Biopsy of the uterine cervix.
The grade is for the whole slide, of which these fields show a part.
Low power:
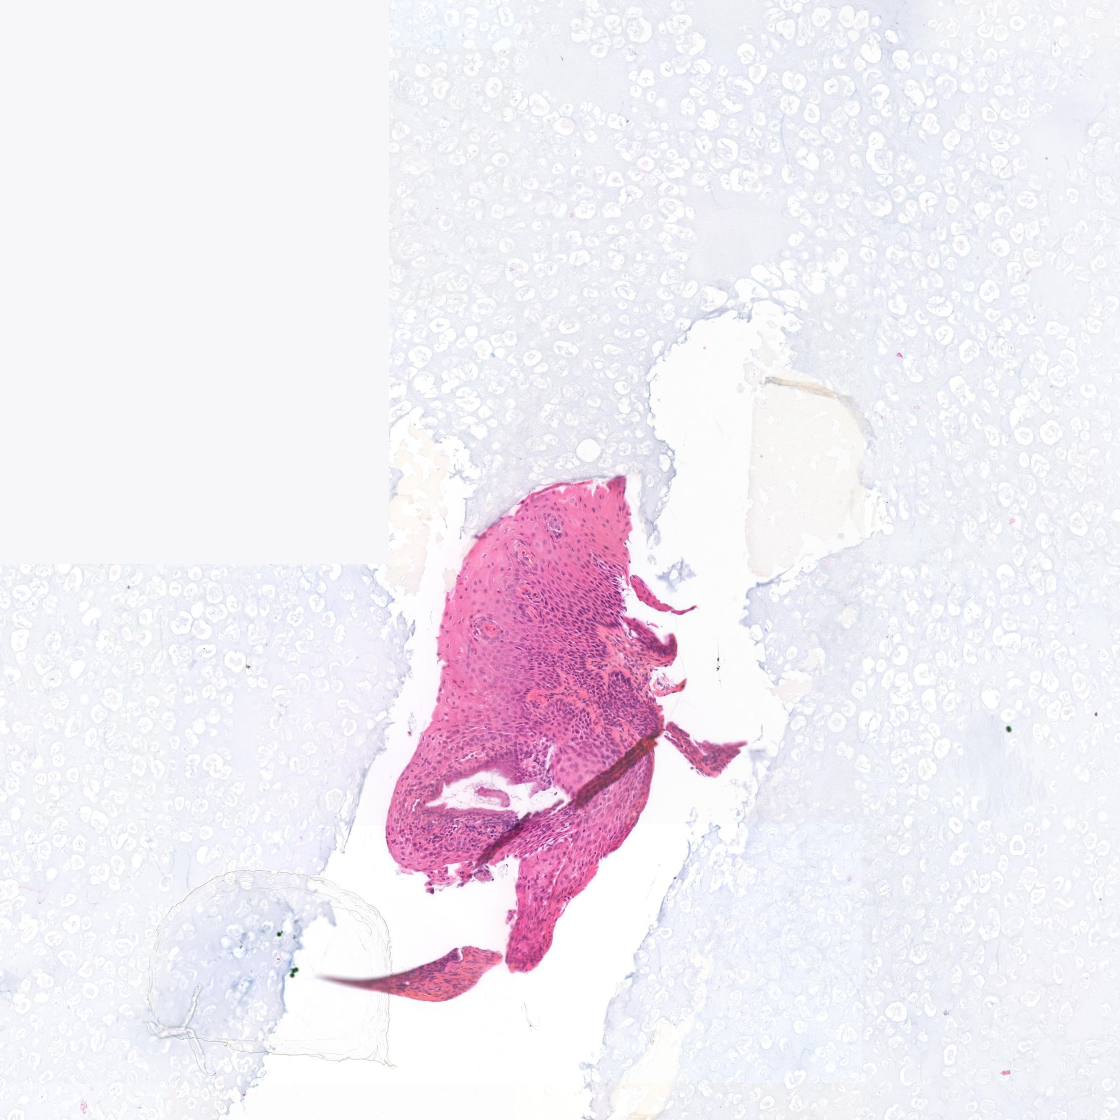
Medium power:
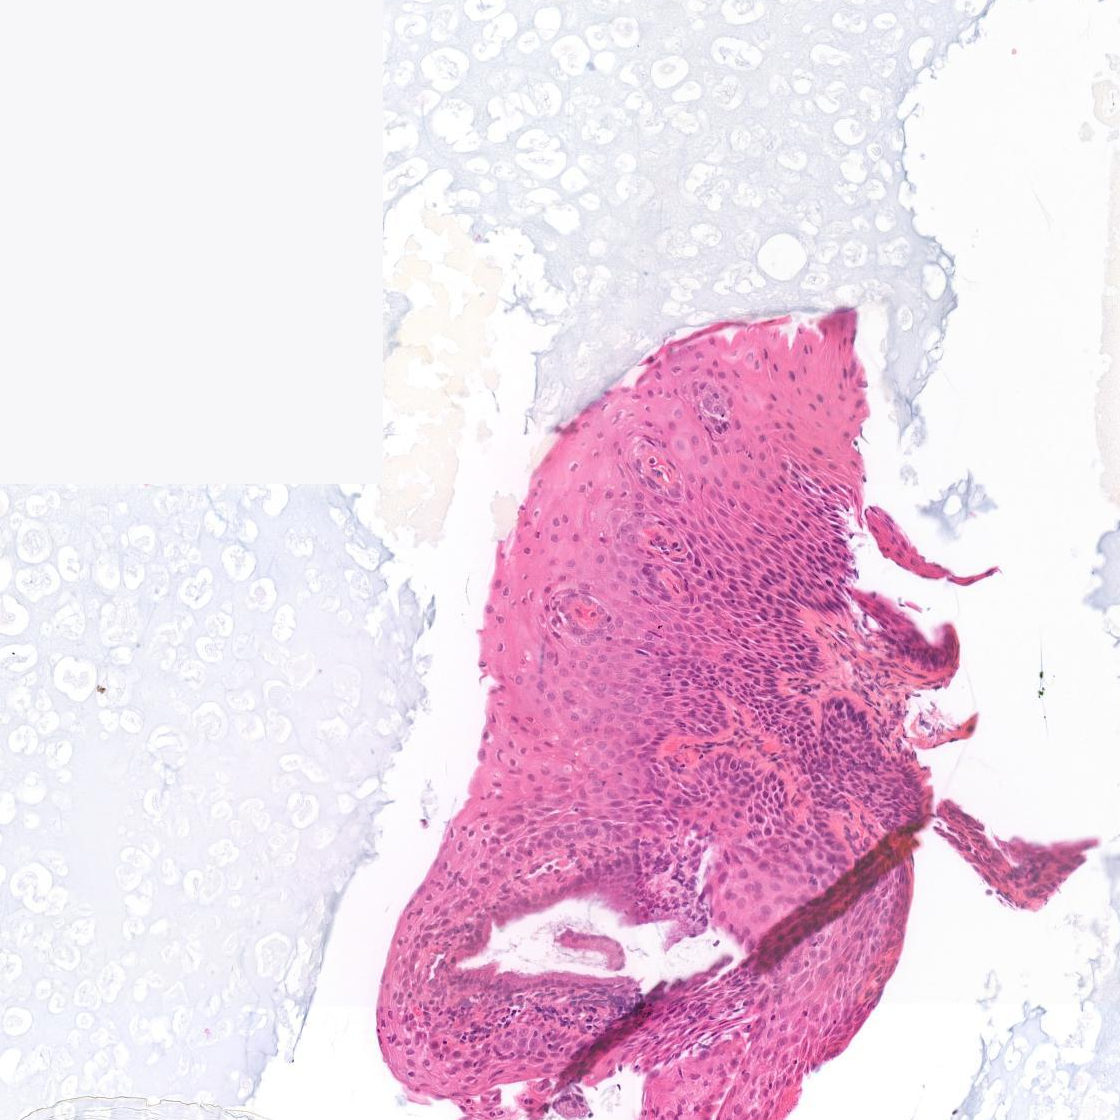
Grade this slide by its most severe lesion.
Most severe finding on the slide: benign (normal or subnormal).